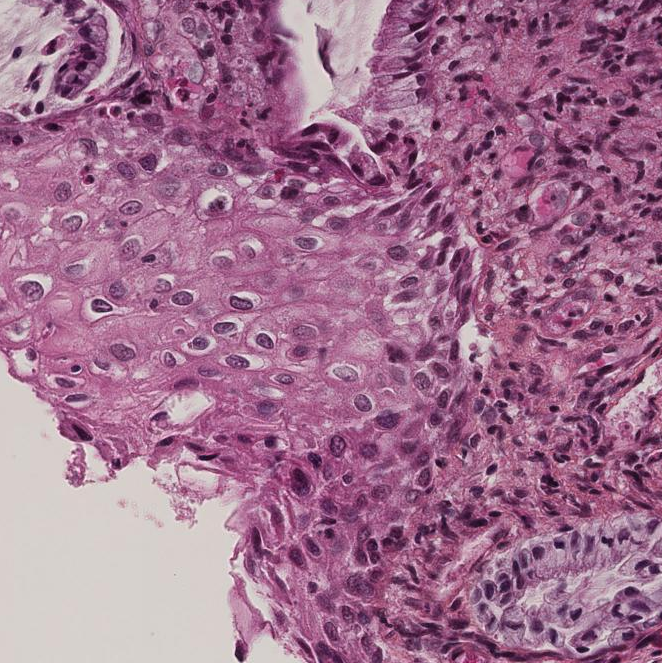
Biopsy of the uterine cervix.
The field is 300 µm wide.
LSIL (low-grade squamous intraepithelial lesion).